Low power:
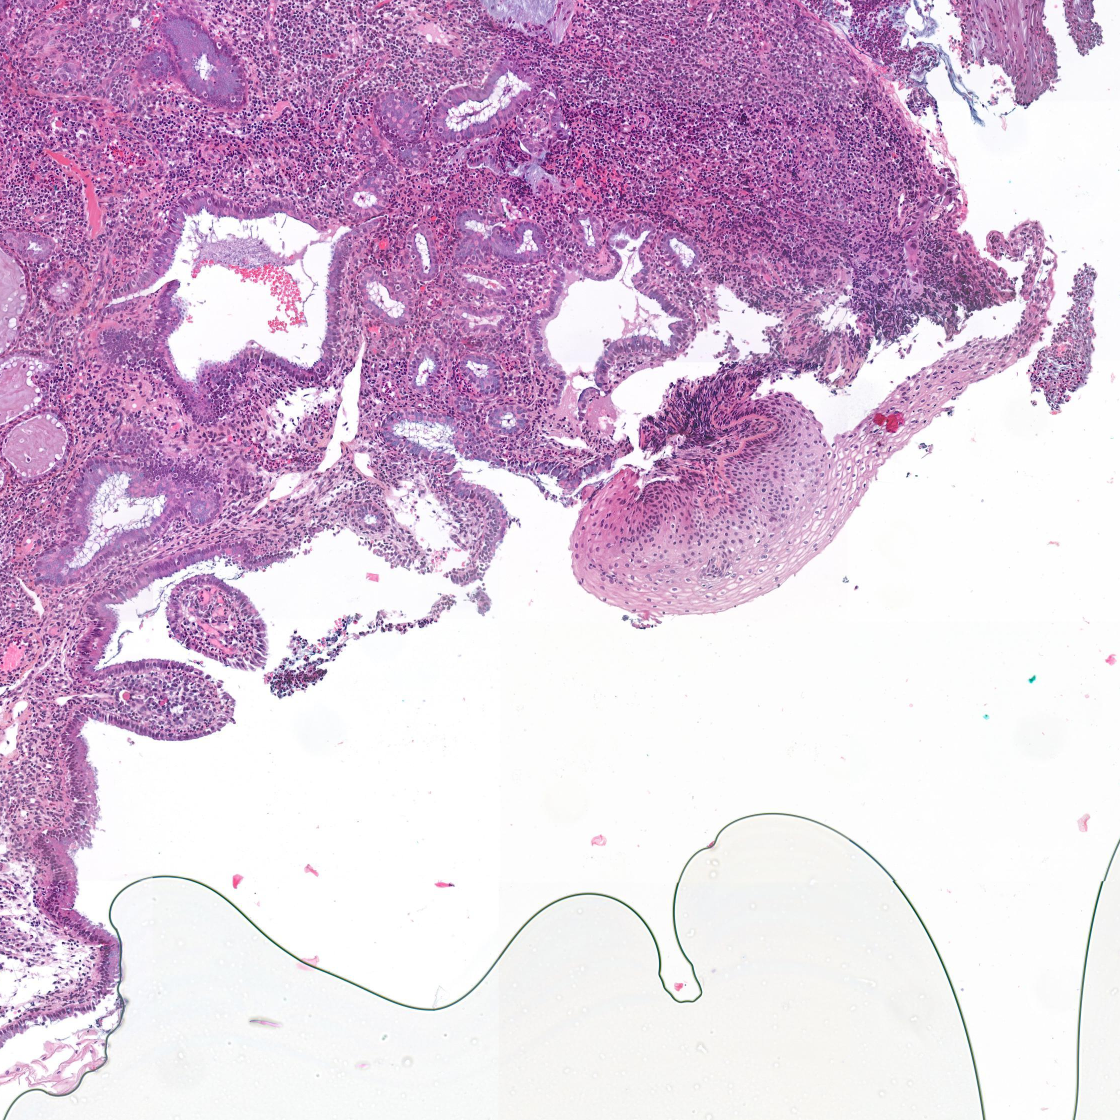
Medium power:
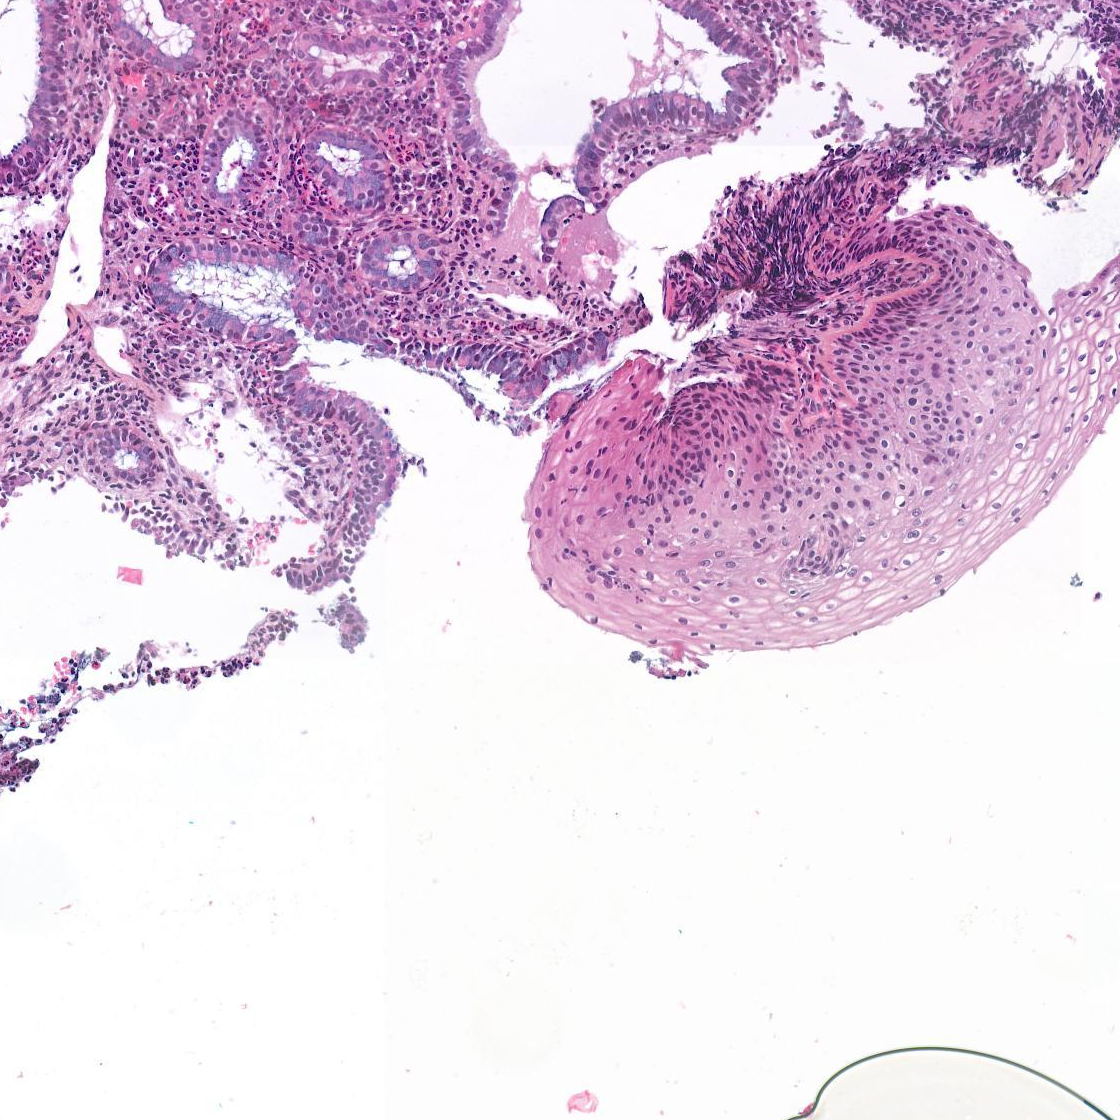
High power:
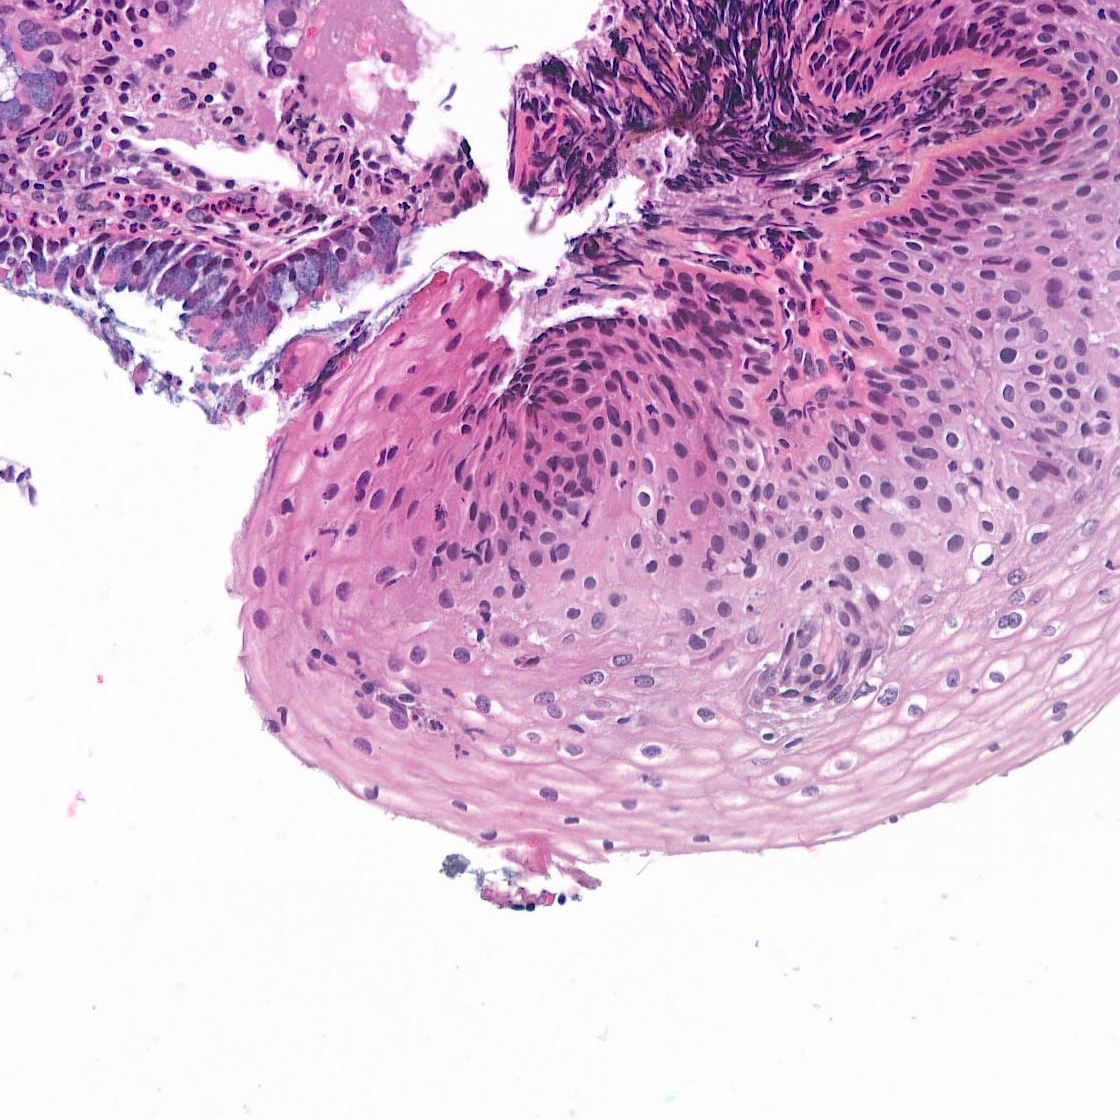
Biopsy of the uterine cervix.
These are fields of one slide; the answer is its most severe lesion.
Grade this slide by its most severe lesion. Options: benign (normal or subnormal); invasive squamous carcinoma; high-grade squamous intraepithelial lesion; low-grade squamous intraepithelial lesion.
Benign (normal or subnormal).